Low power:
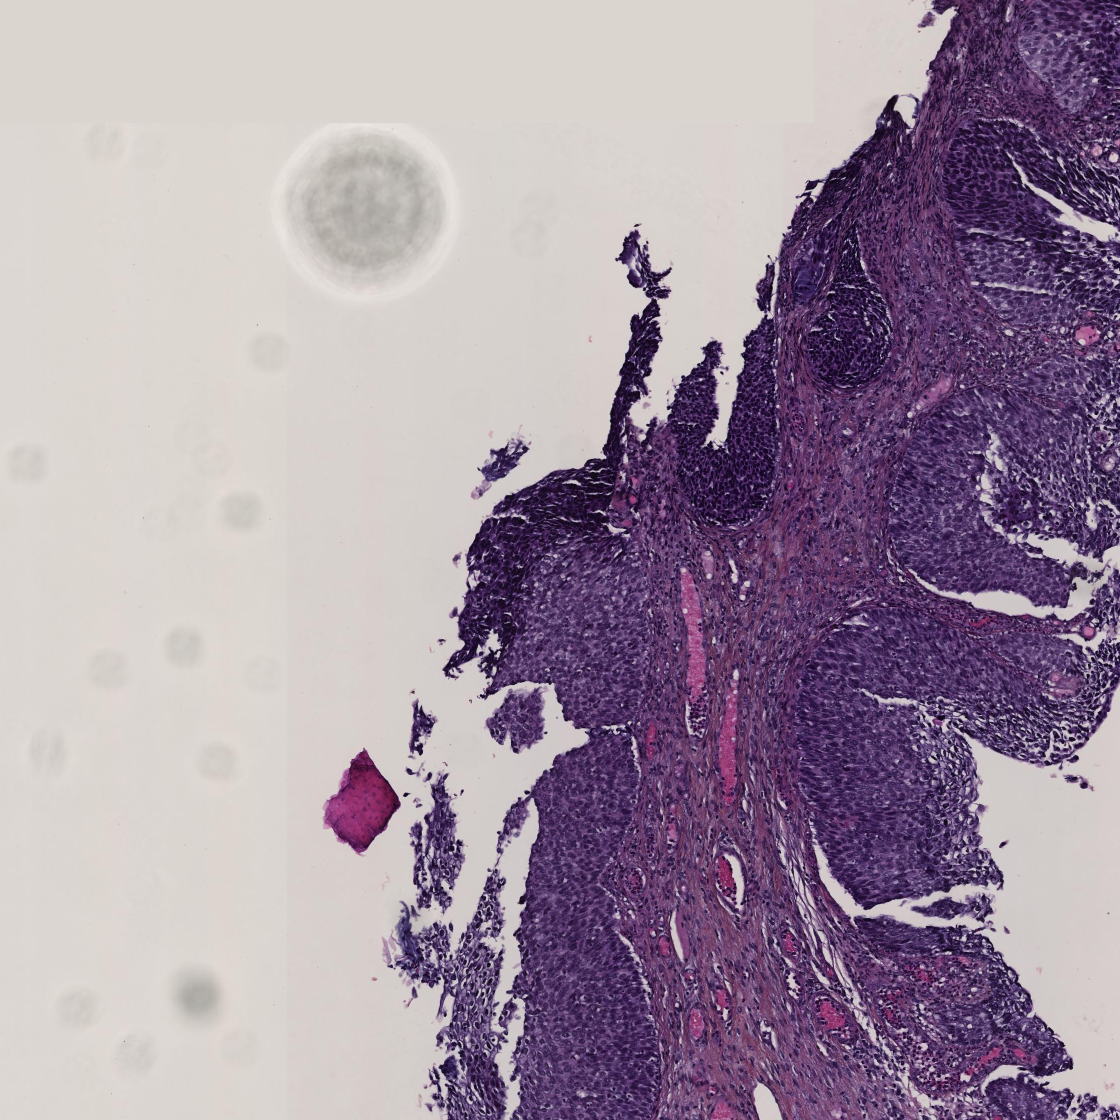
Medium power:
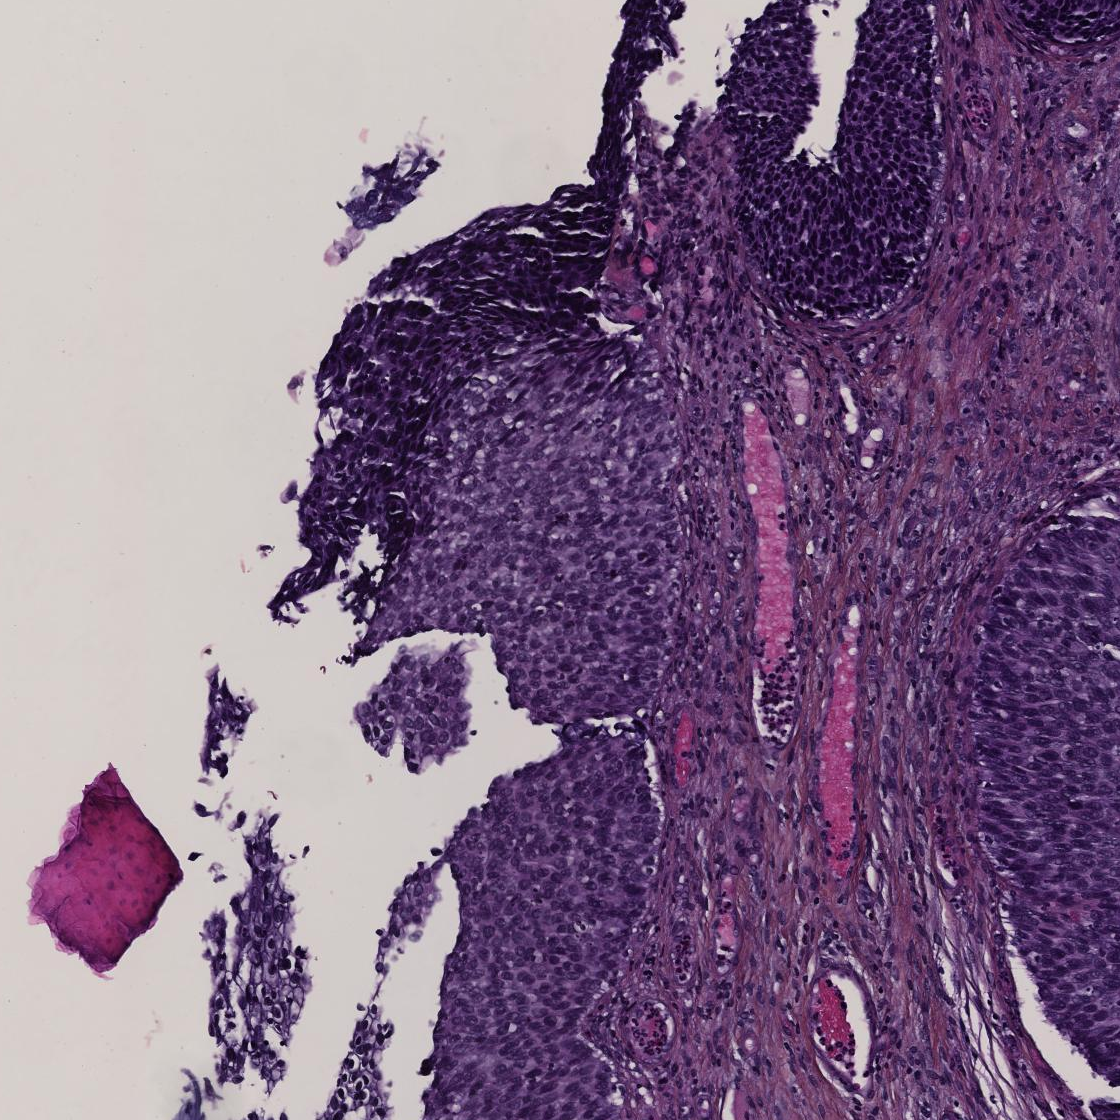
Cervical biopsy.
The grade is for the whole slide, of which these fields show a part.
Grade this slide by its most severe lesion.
HSIL (high-grade squamous intraepithelial lesion).